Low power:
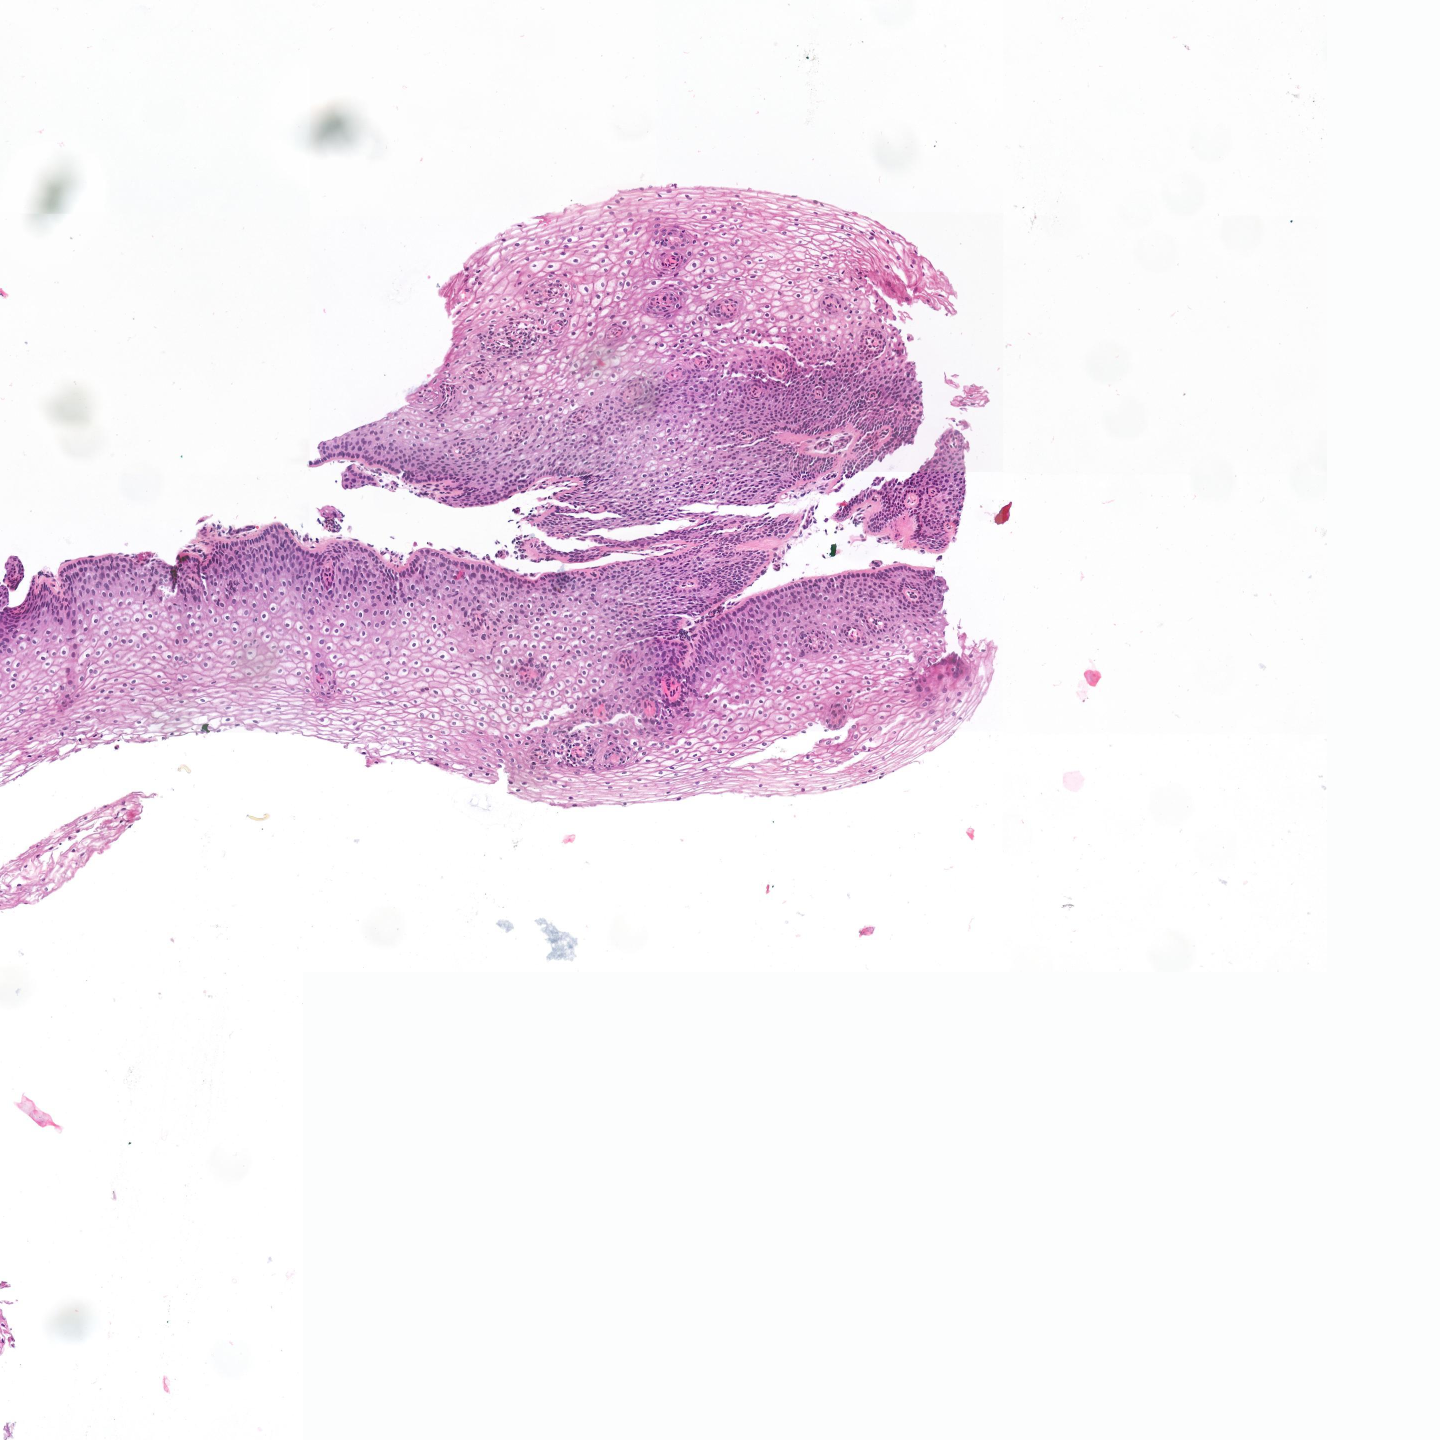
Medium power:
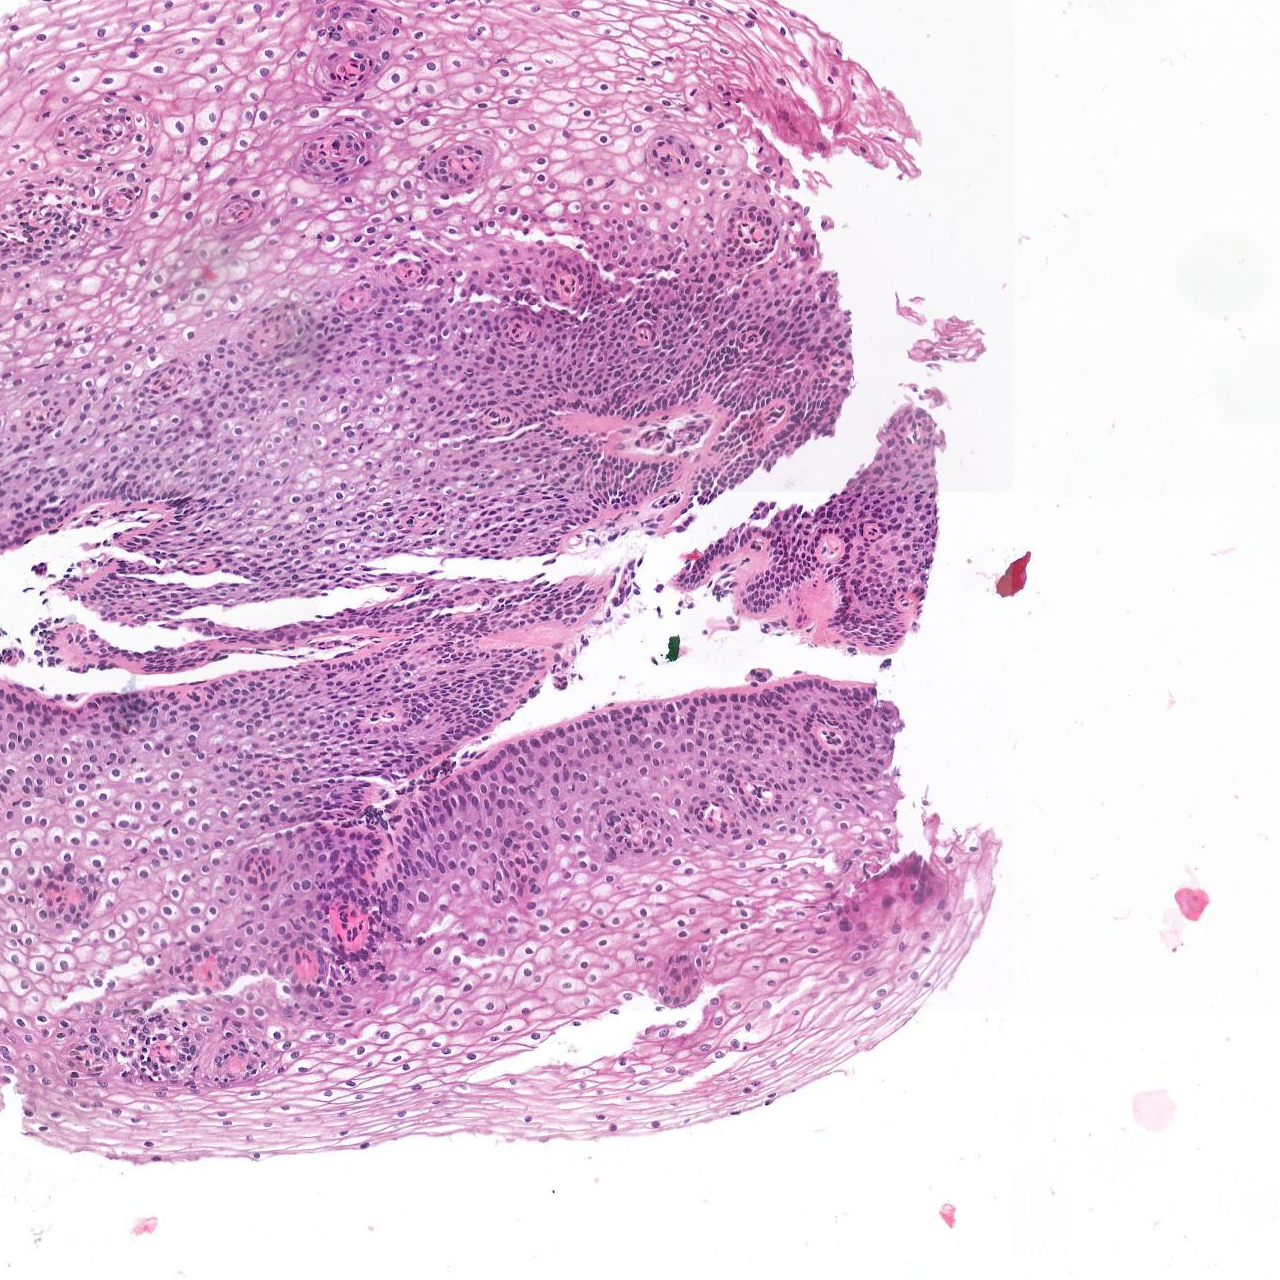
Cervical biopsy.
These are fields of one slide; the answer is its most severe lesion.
Slide grade: benign (normal or subnormal).